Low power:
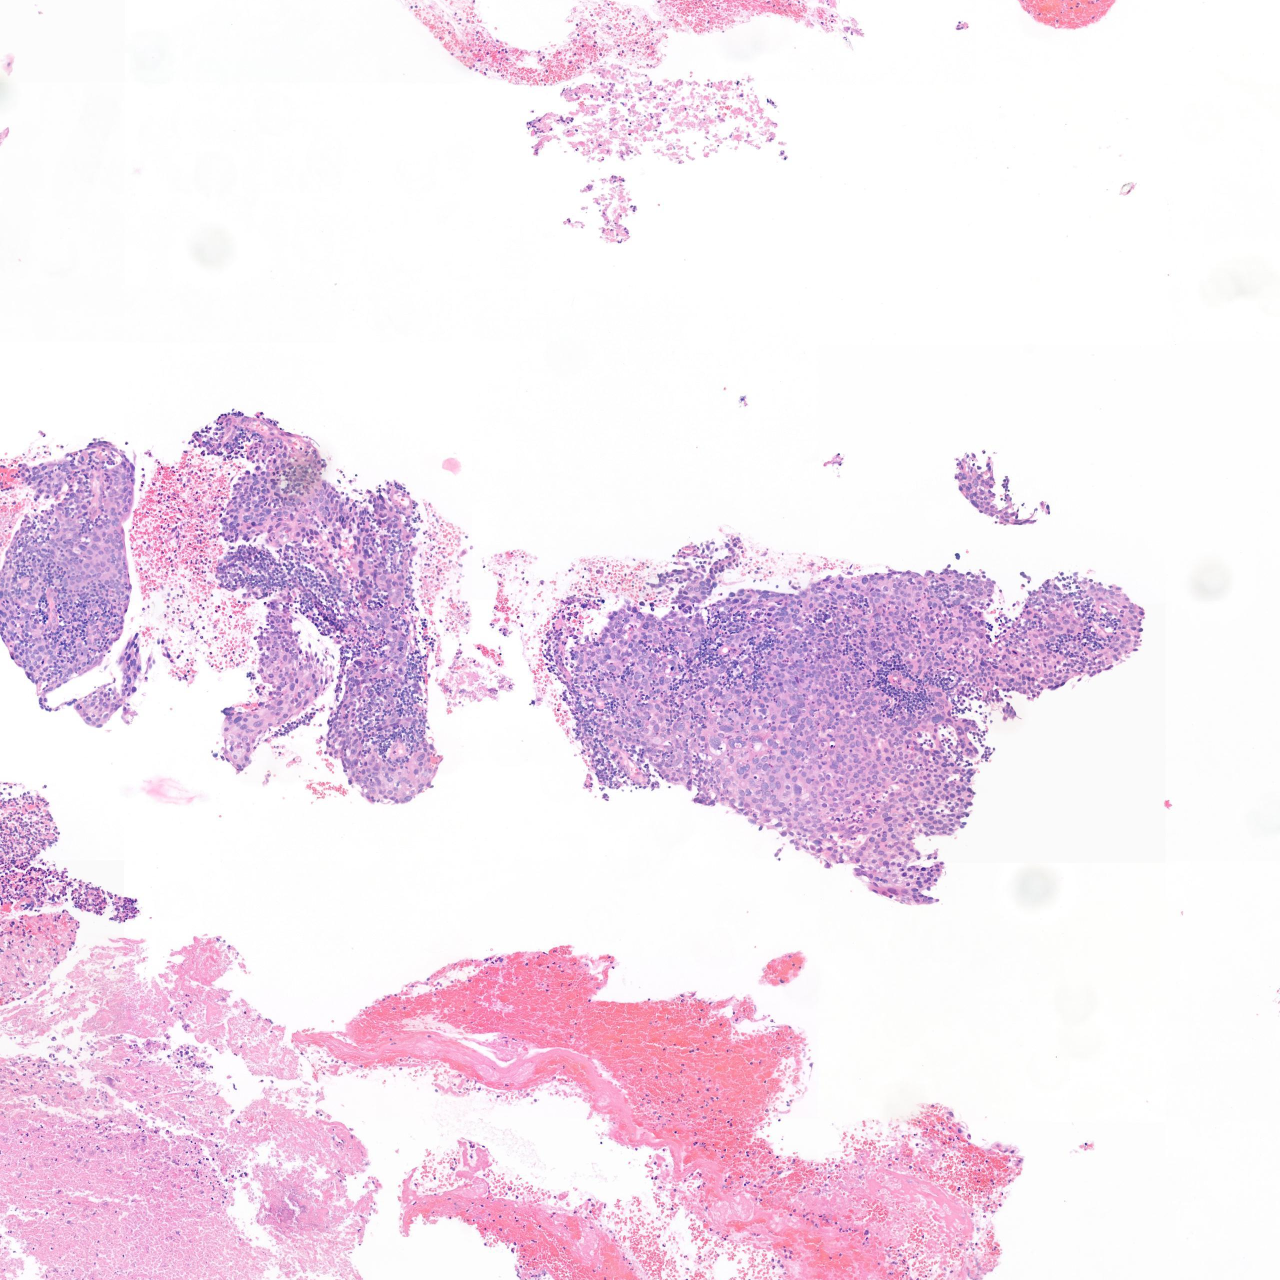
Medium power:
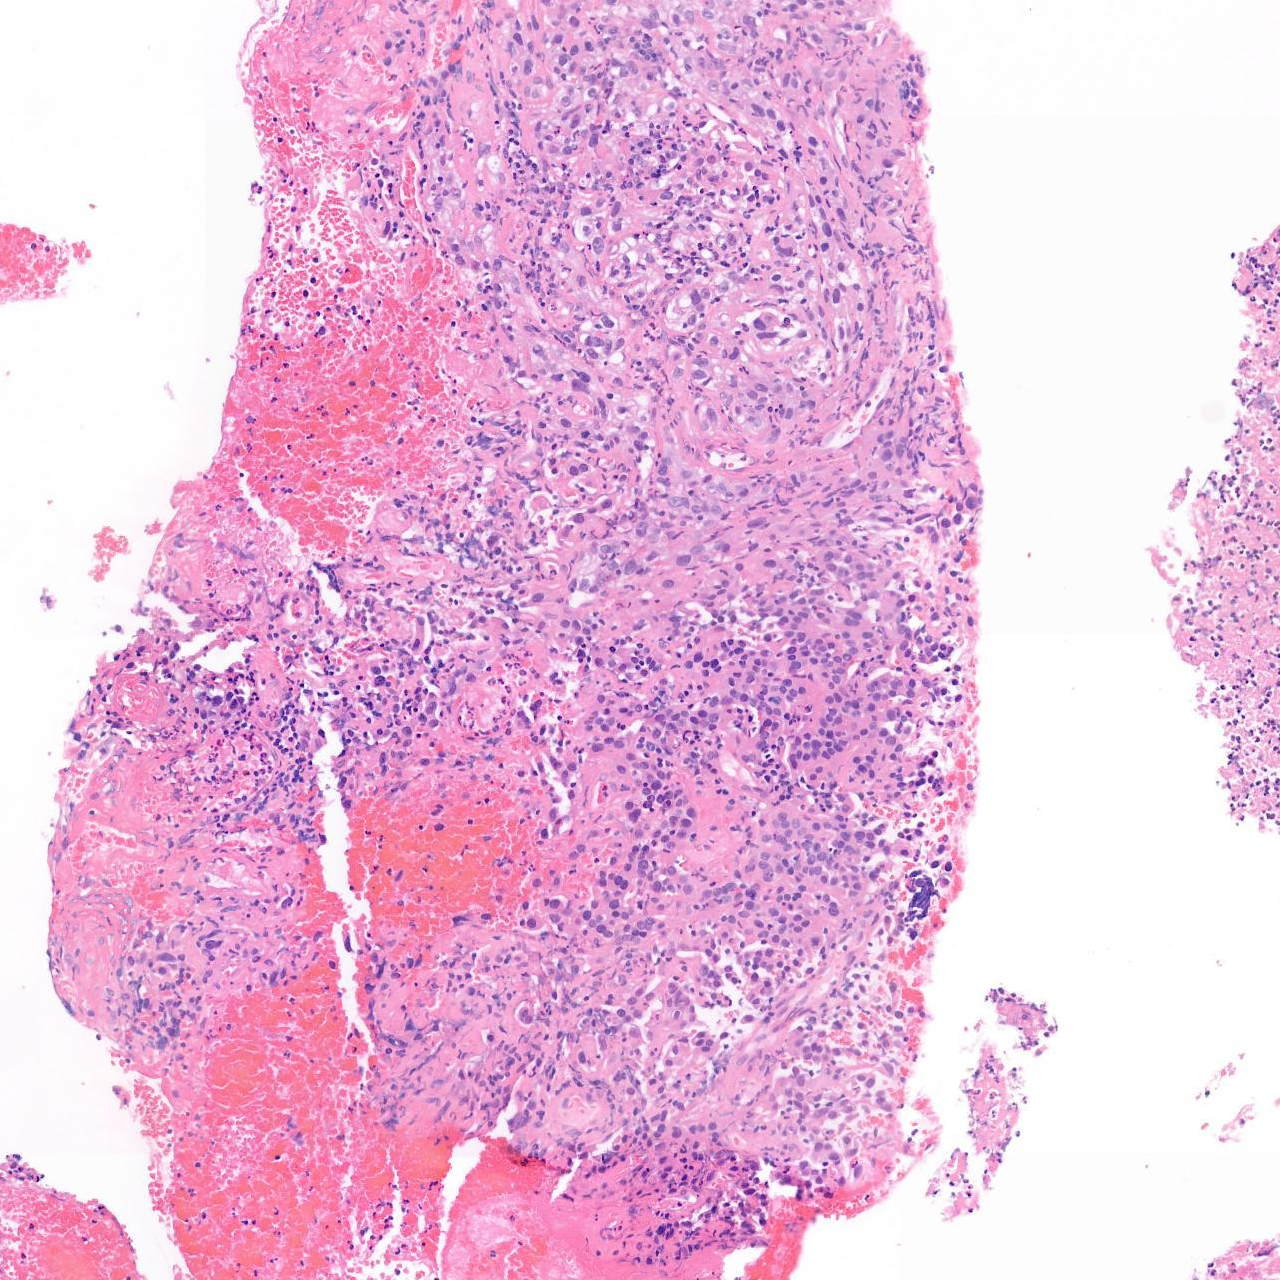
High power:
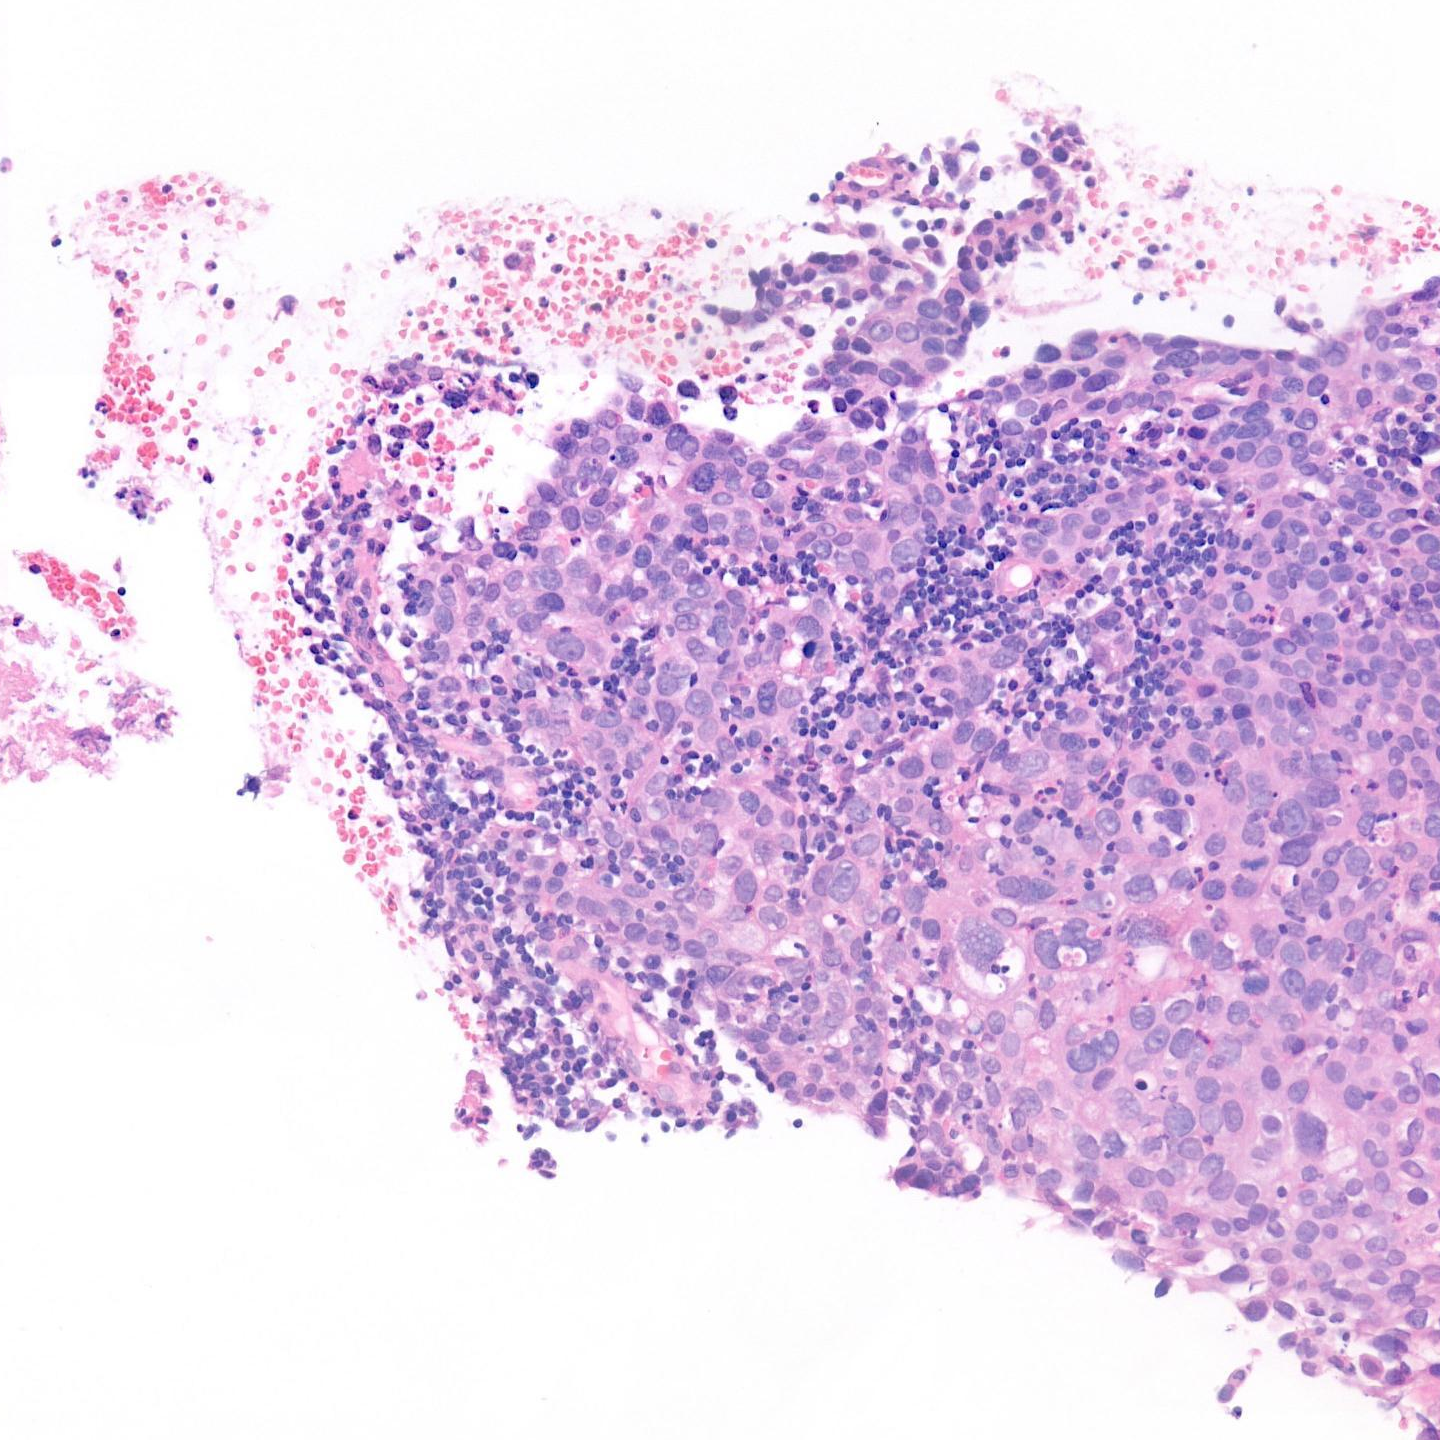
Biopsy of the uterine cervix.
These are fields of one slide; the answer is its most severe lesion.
Slide grade: invasive squamous carcinoma.